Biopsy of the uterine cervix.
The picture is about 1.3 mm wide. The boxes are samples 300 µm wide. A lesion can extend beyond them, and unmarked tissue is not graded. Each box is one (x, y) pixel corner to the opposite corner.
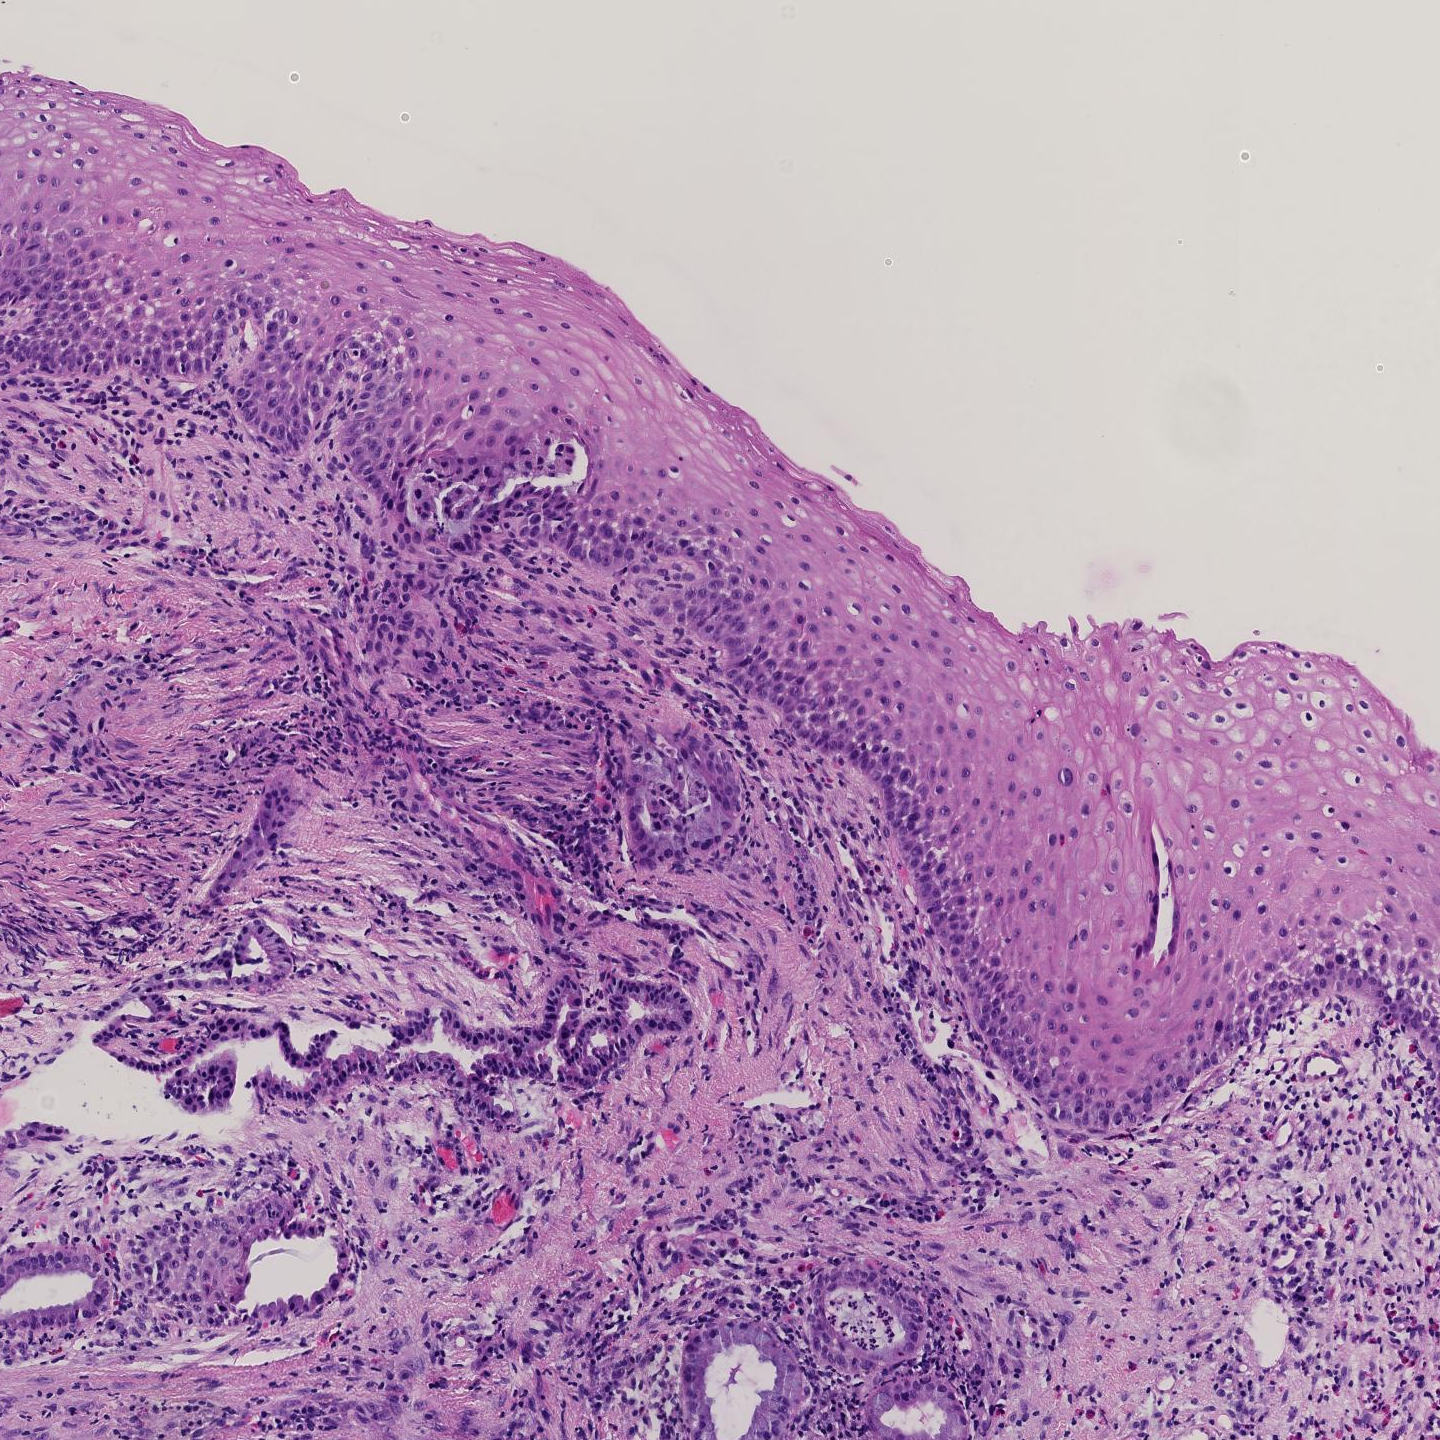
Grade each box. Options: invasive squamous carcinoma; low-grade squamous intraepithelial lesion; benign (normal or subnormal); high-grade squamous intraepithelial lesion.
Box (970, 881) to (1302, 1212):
Benign (normal or subnormal).
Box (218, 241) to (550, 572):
Benign (normal or subnormal).